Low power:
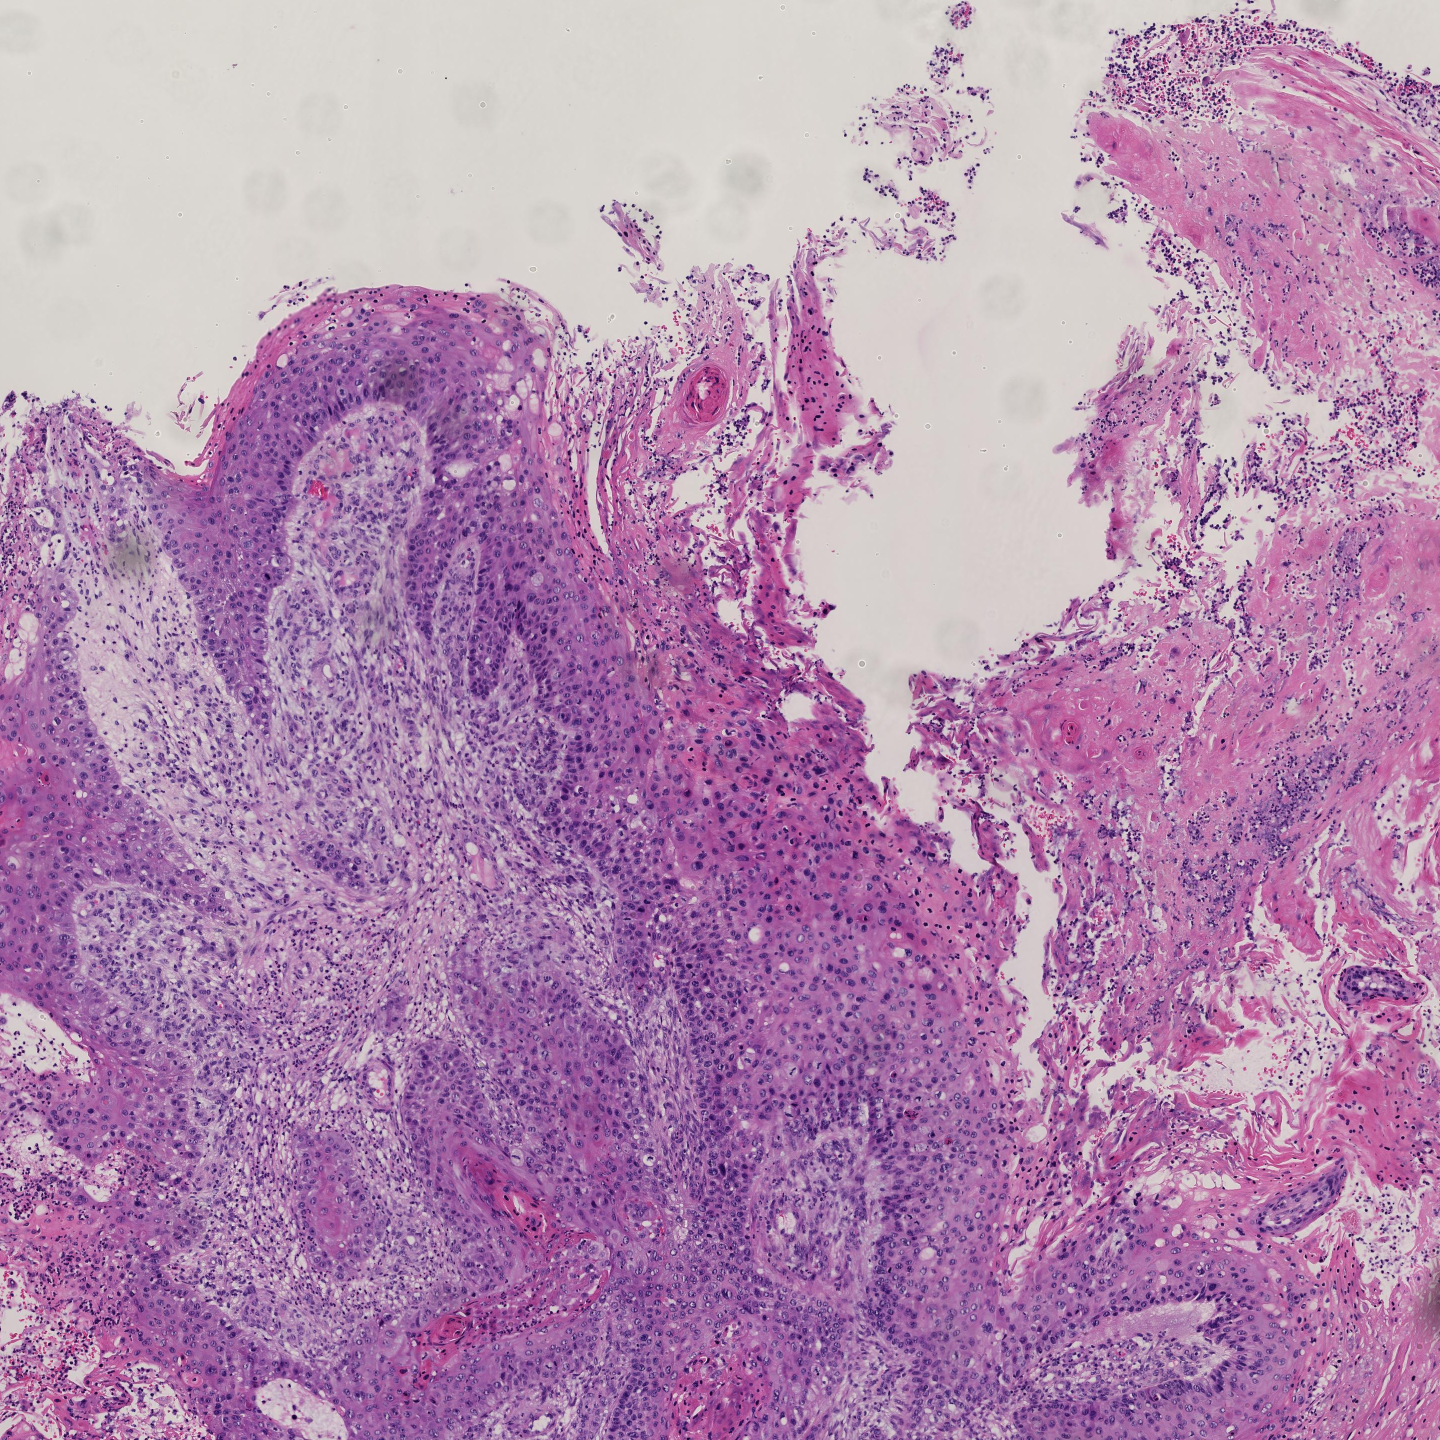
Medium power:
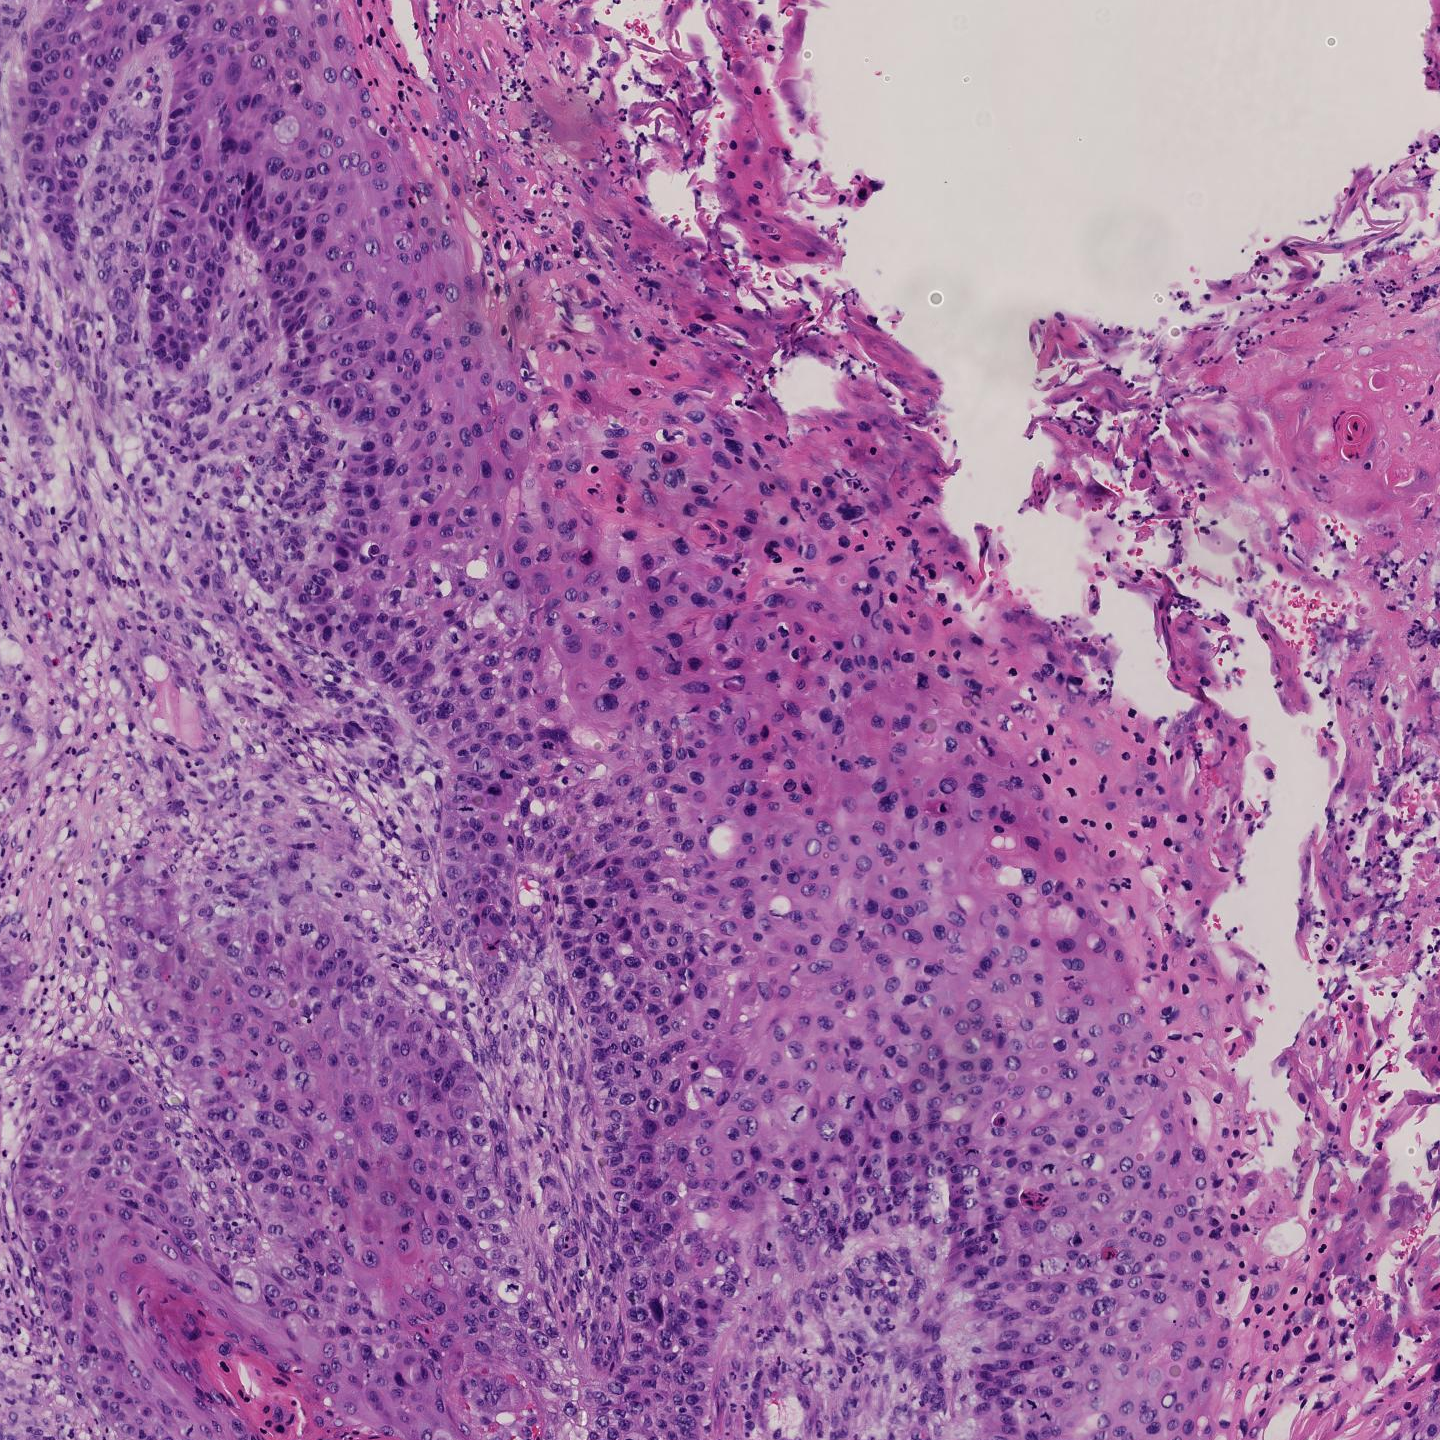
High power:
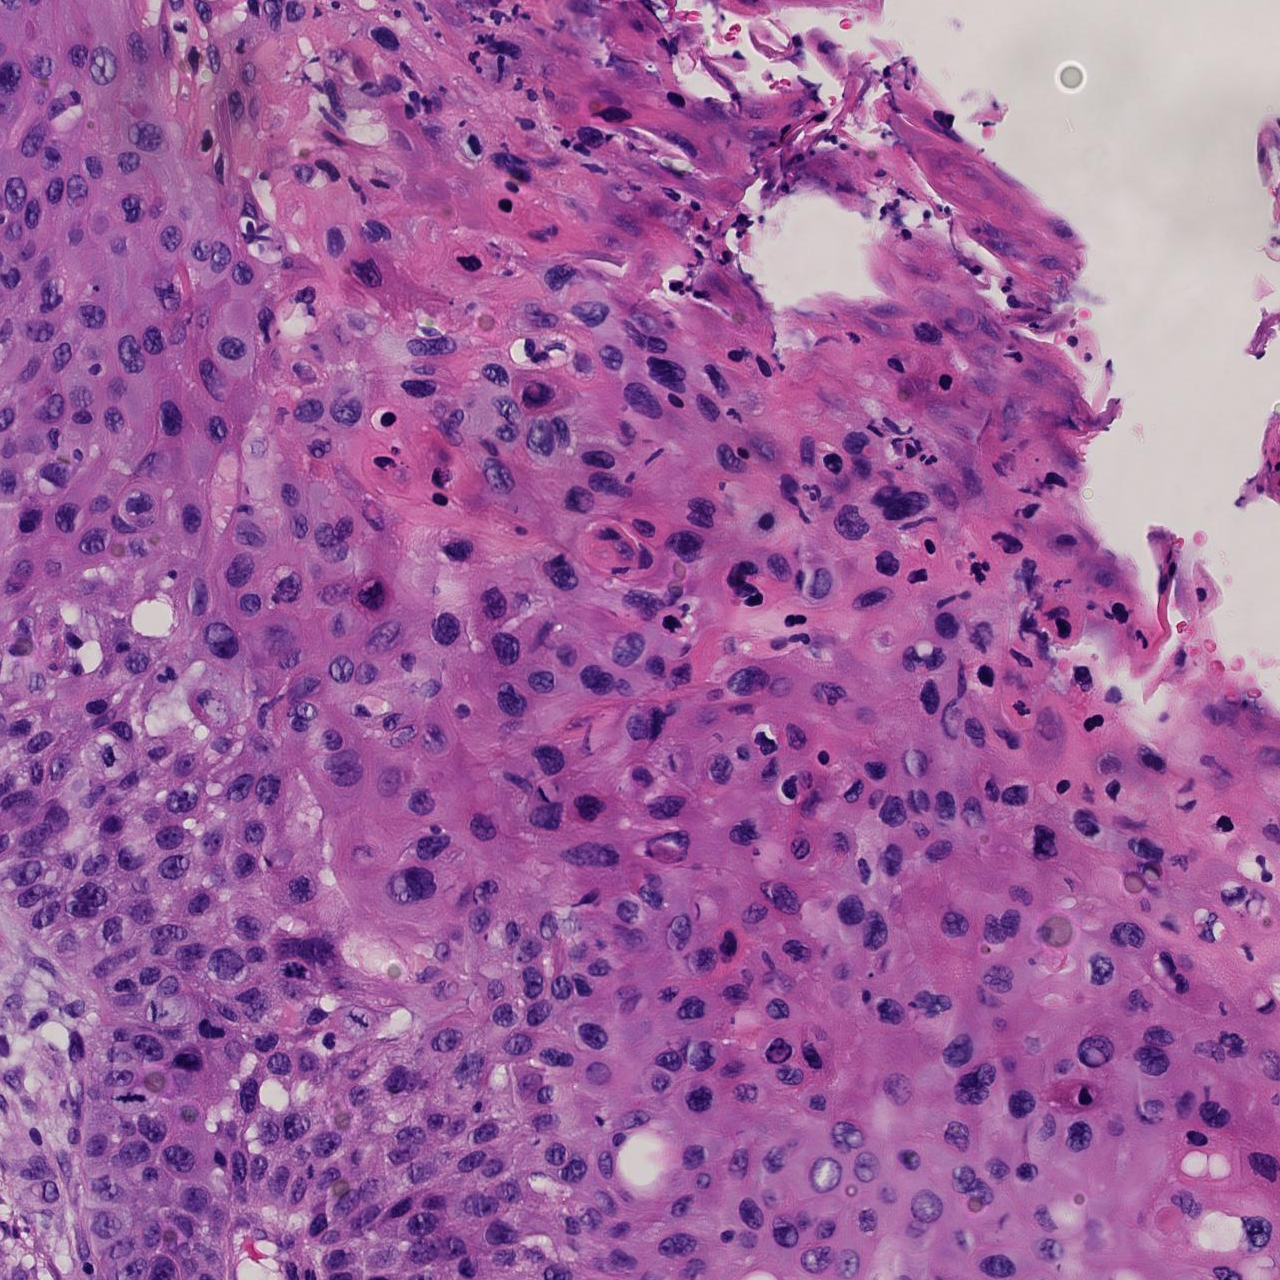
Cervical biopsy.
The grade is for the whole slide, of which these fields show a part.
Most severe finding on the slide: invasive cancer (squamous carcinoma).